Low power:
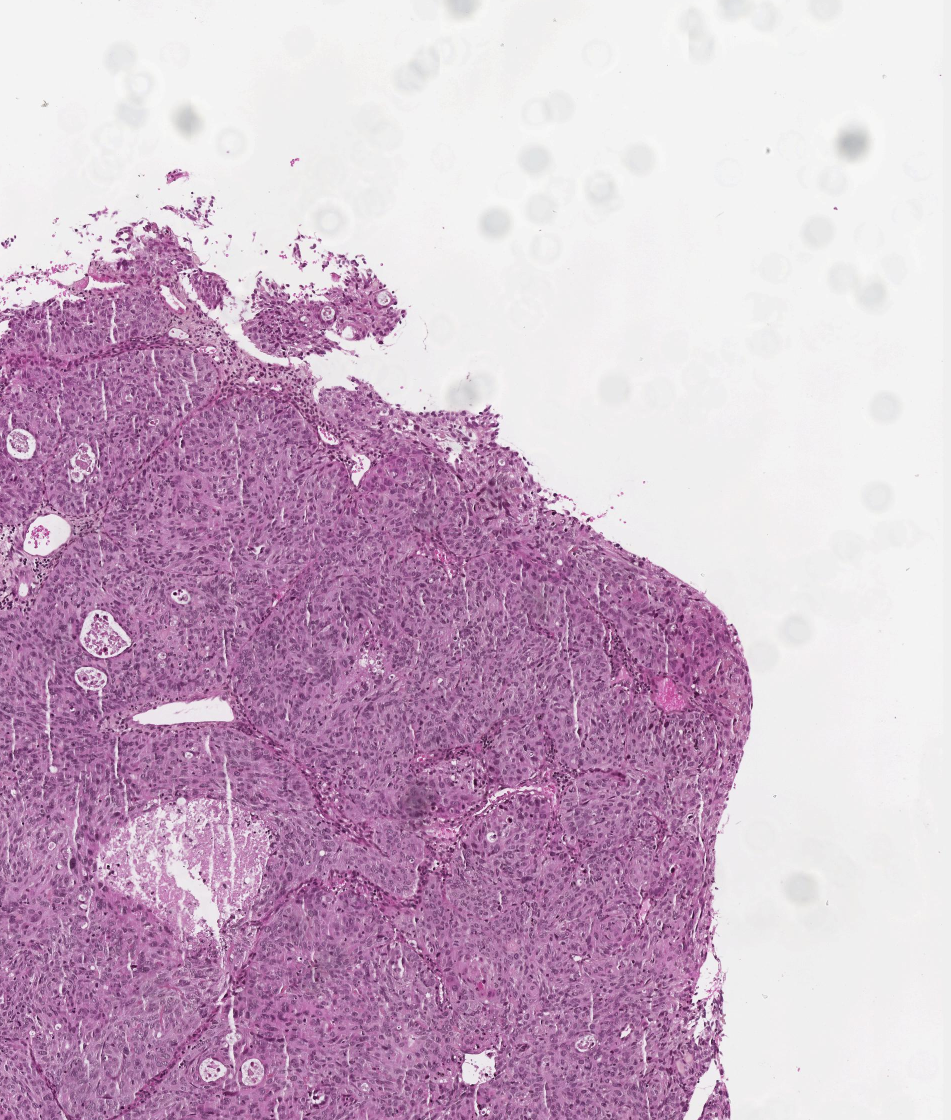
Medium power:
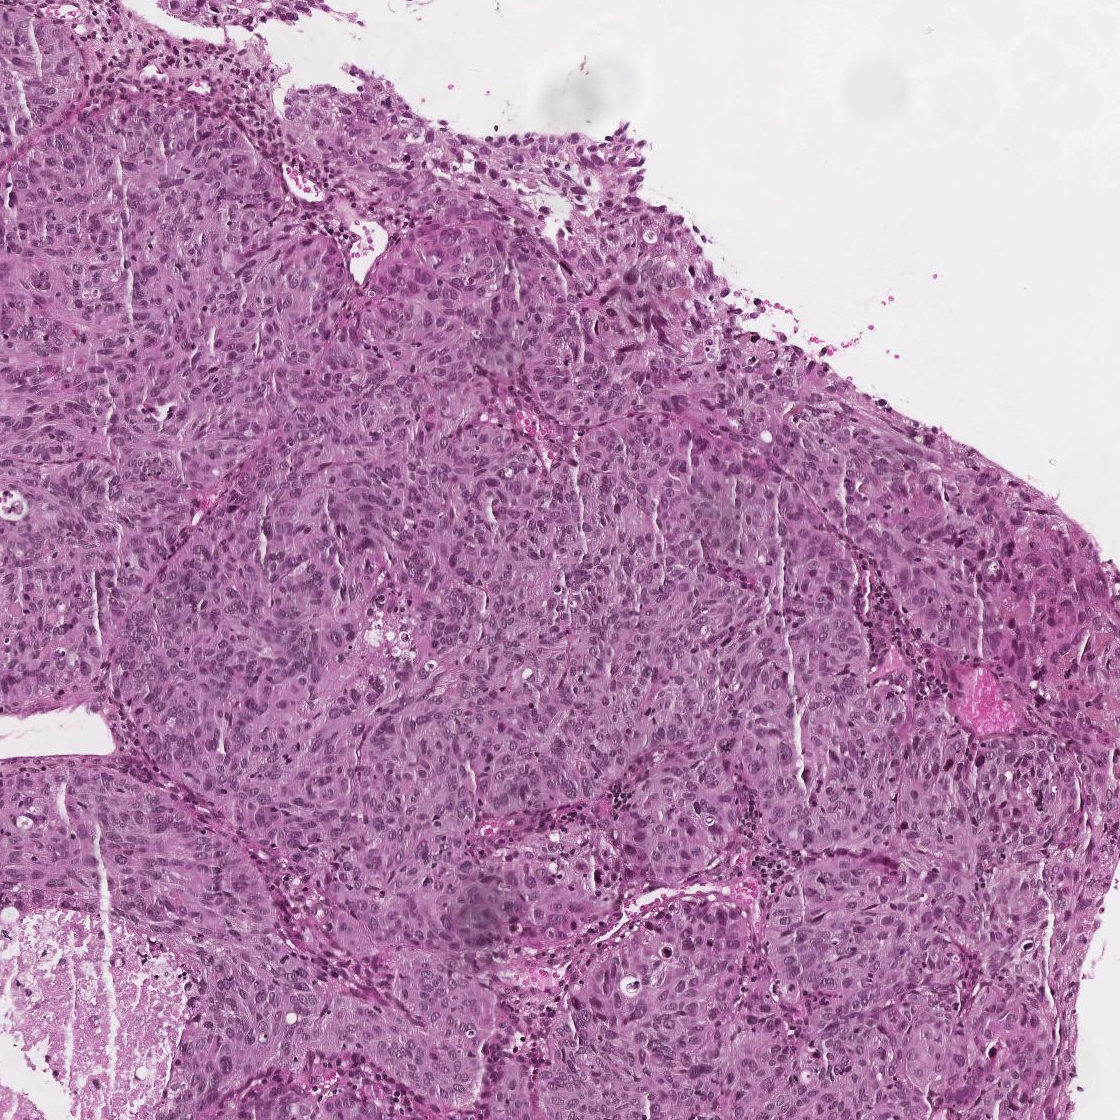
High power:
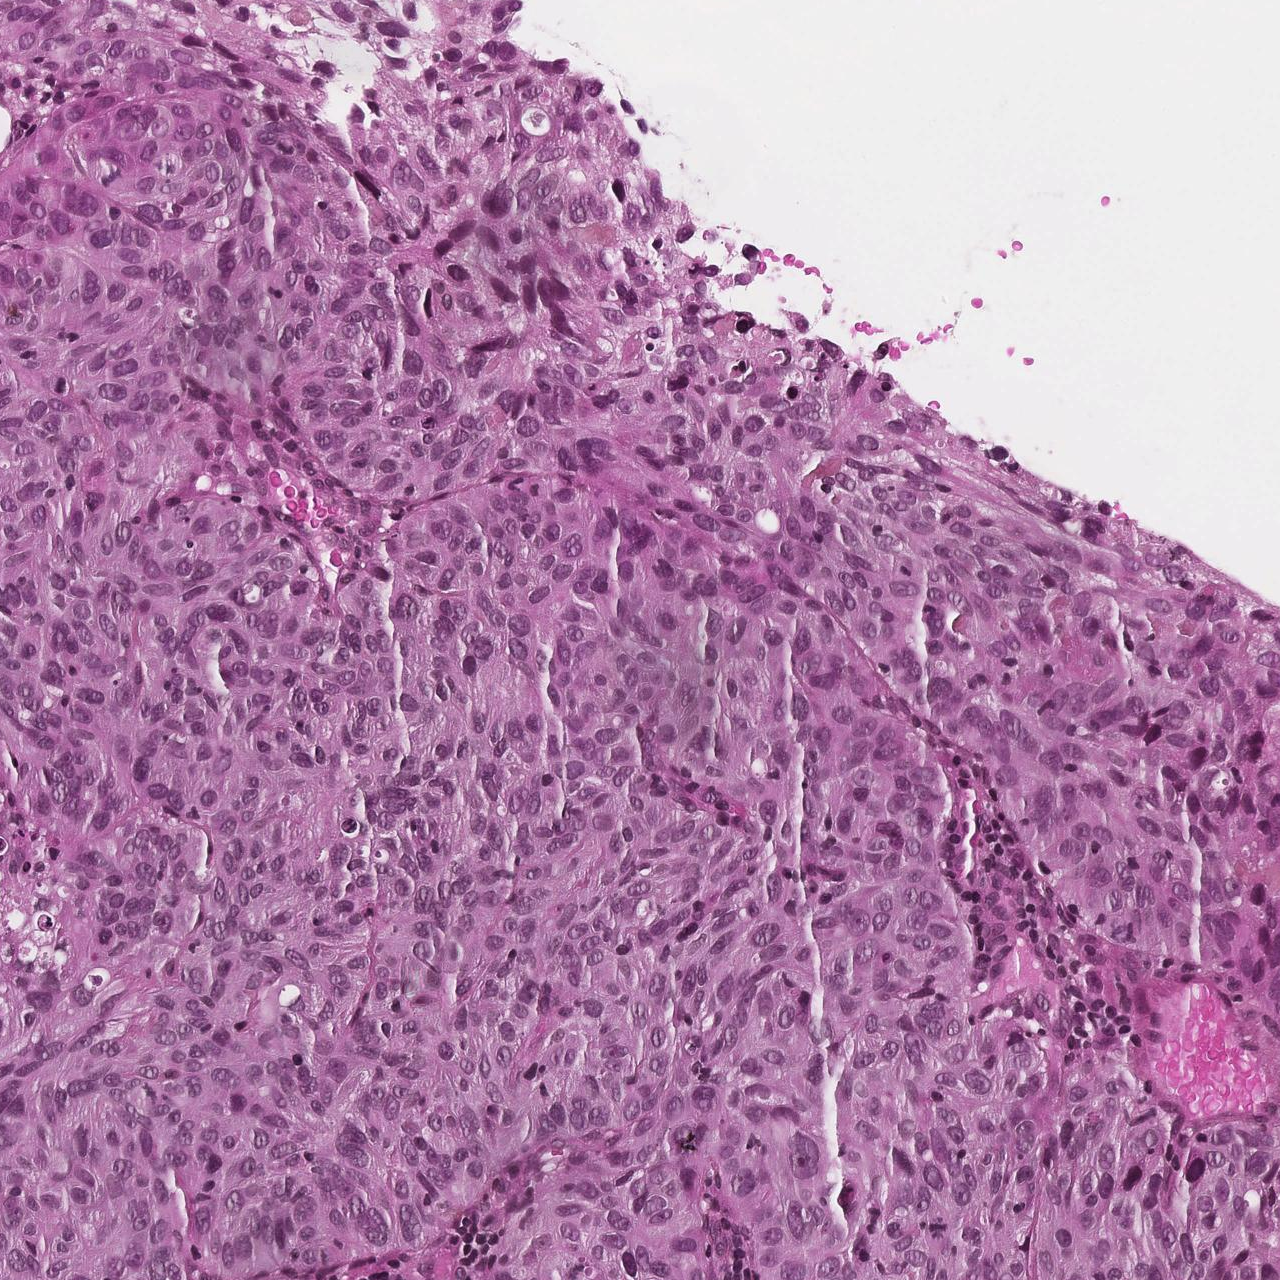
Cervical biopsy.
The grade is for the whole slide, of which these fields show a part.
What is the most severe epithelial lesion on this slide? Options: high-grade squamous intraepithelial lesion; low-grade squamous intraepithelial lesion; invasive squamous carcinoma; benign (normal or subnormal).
Invasive squamous carcinoma.